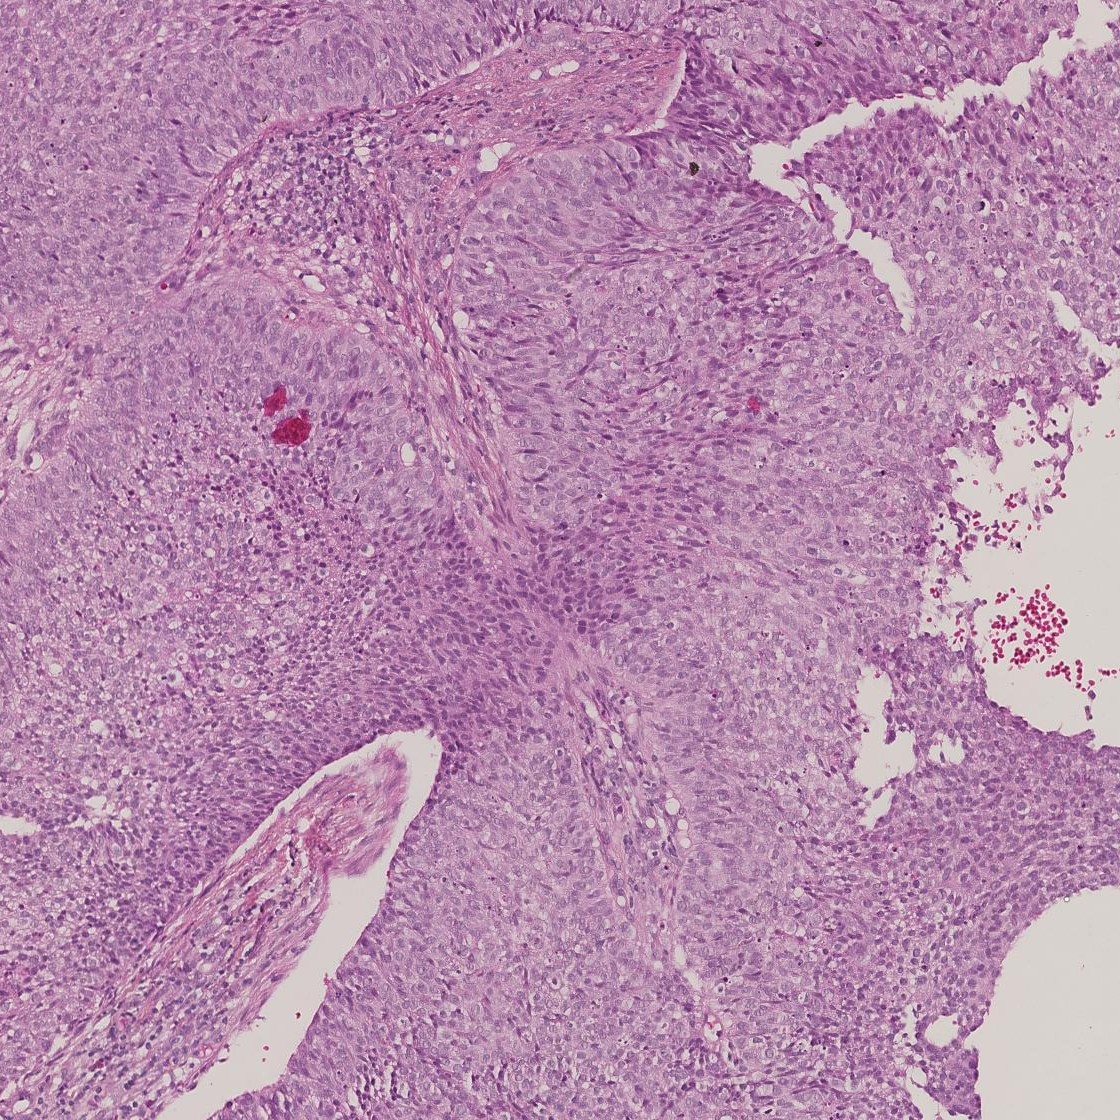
Biopsy of the uterine cervix.
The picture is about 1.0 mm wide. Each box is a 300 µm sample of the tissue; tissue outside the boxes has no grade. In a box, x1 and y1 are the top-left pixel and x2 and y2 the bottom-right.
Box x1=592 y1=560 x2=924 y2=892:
Invasive cancer (squamous carcinoma).